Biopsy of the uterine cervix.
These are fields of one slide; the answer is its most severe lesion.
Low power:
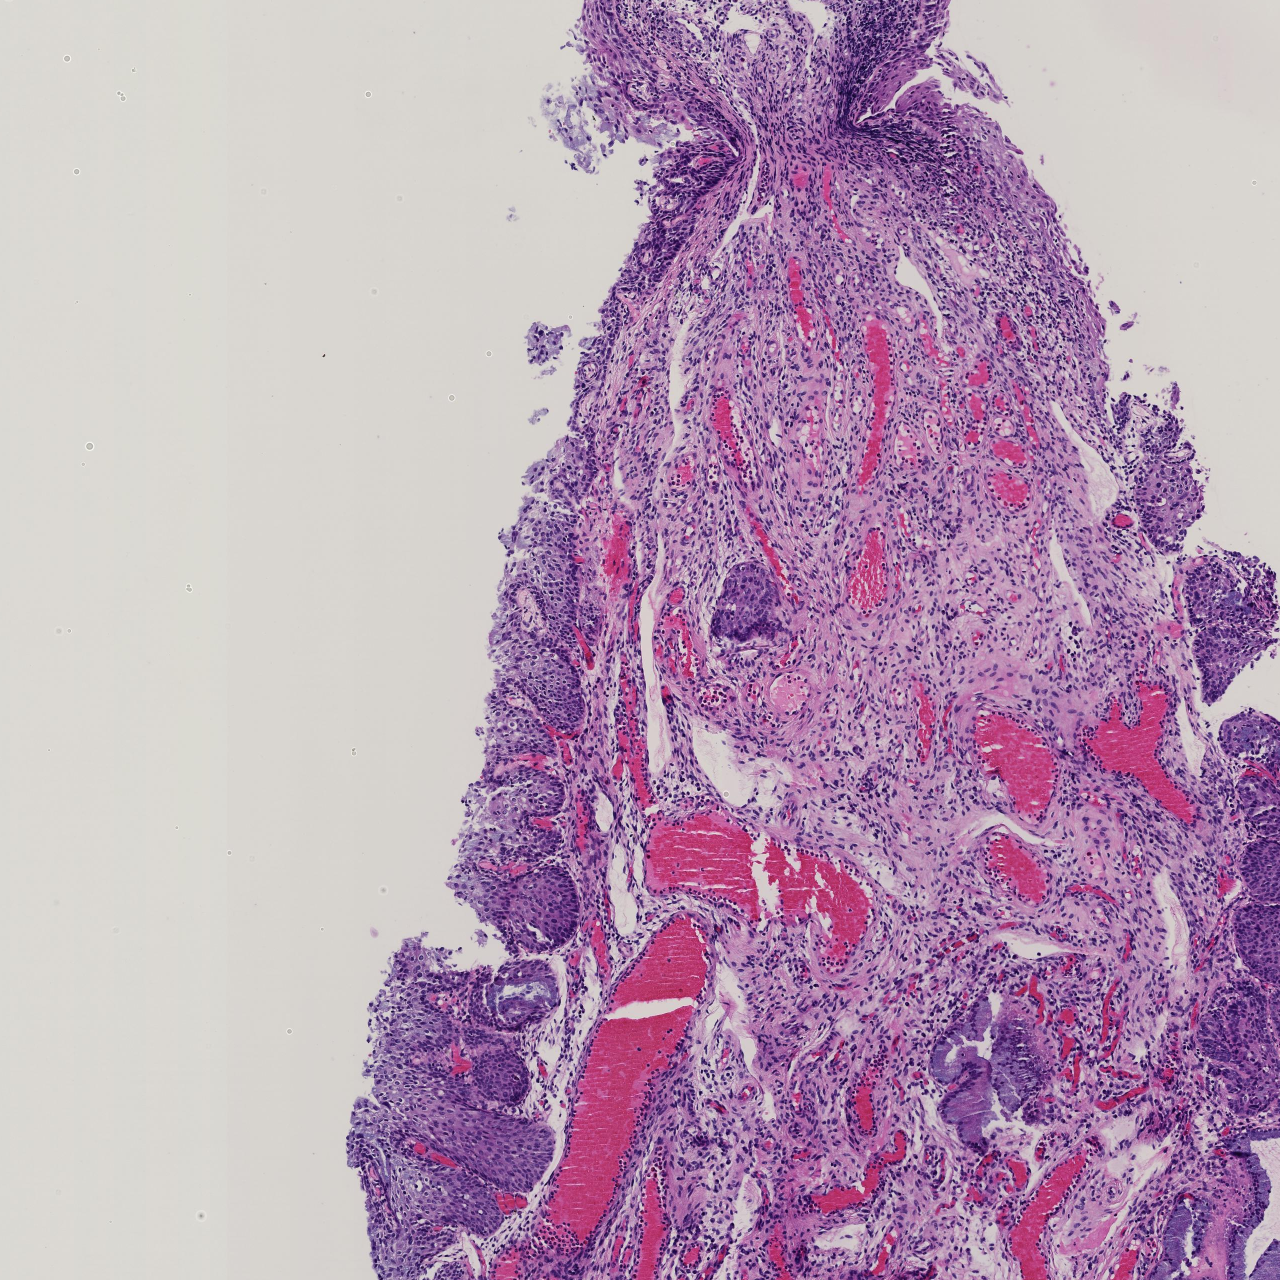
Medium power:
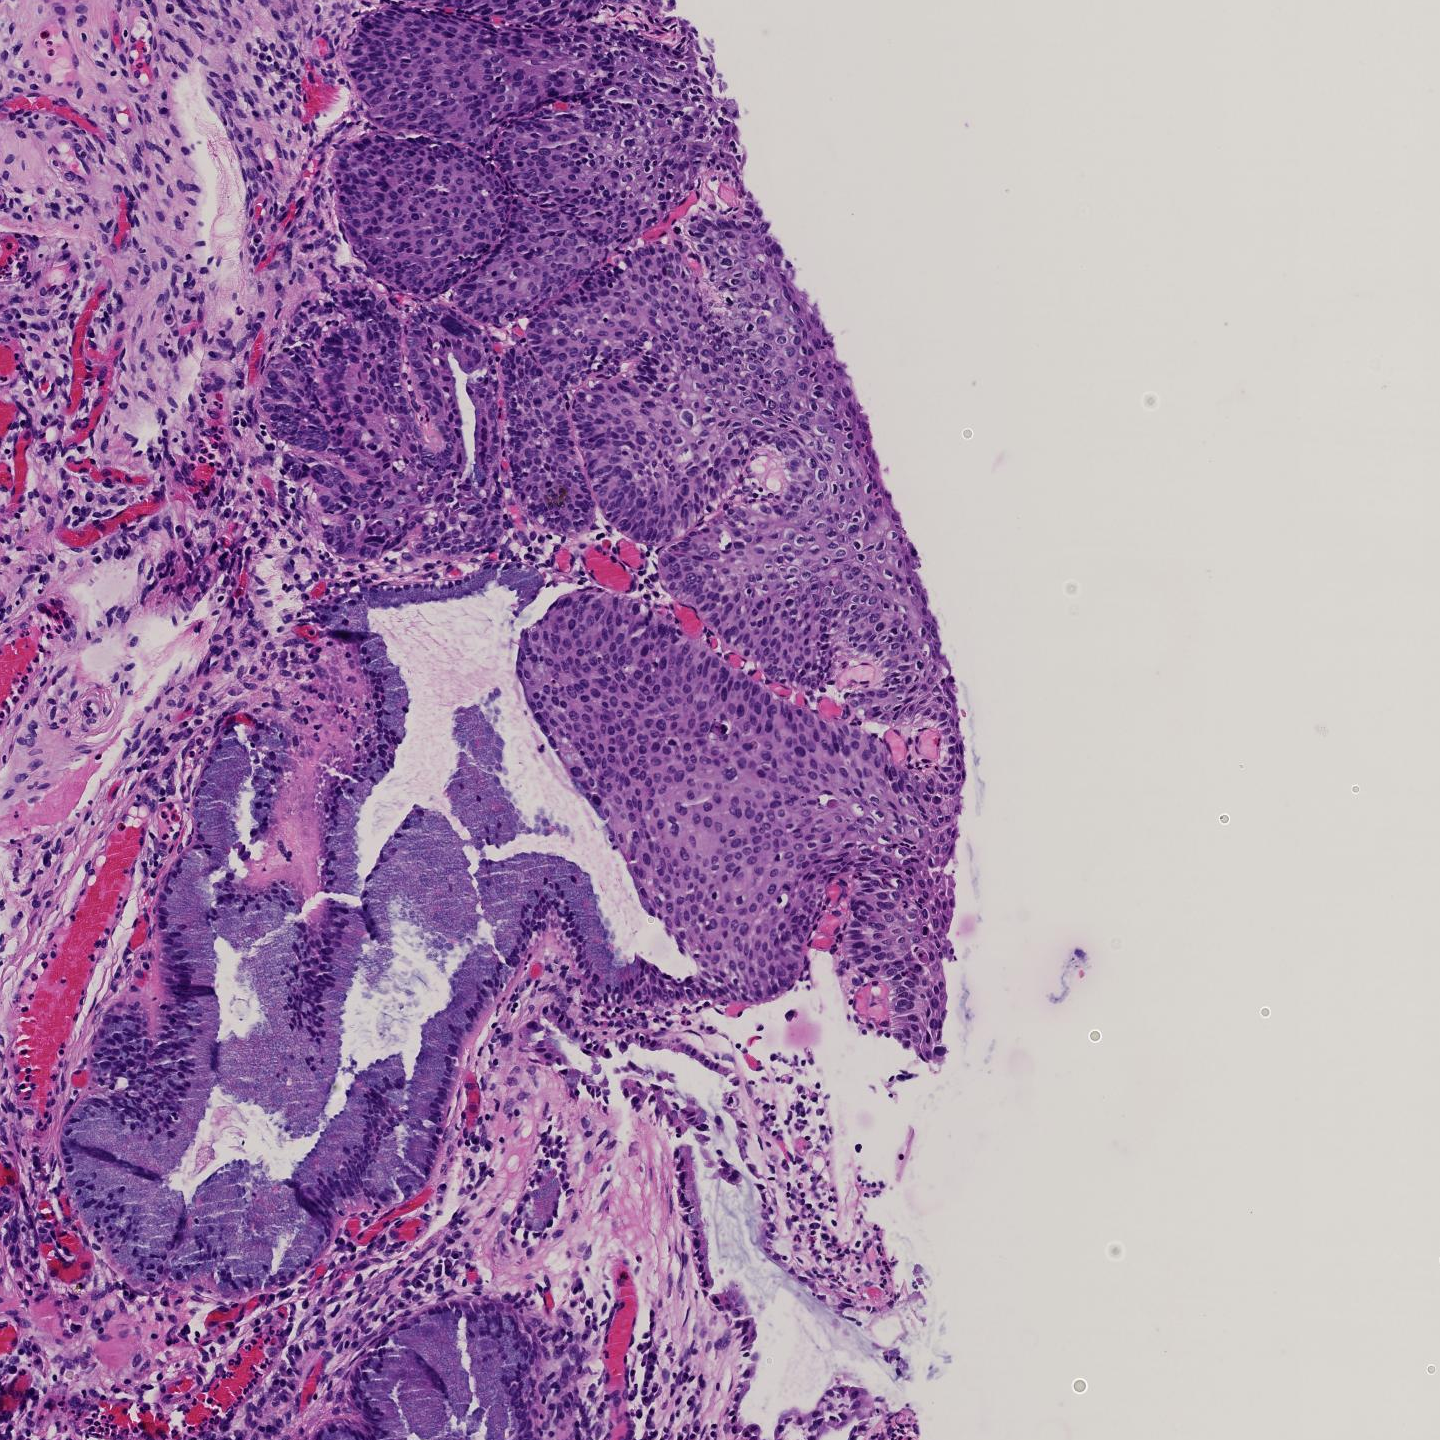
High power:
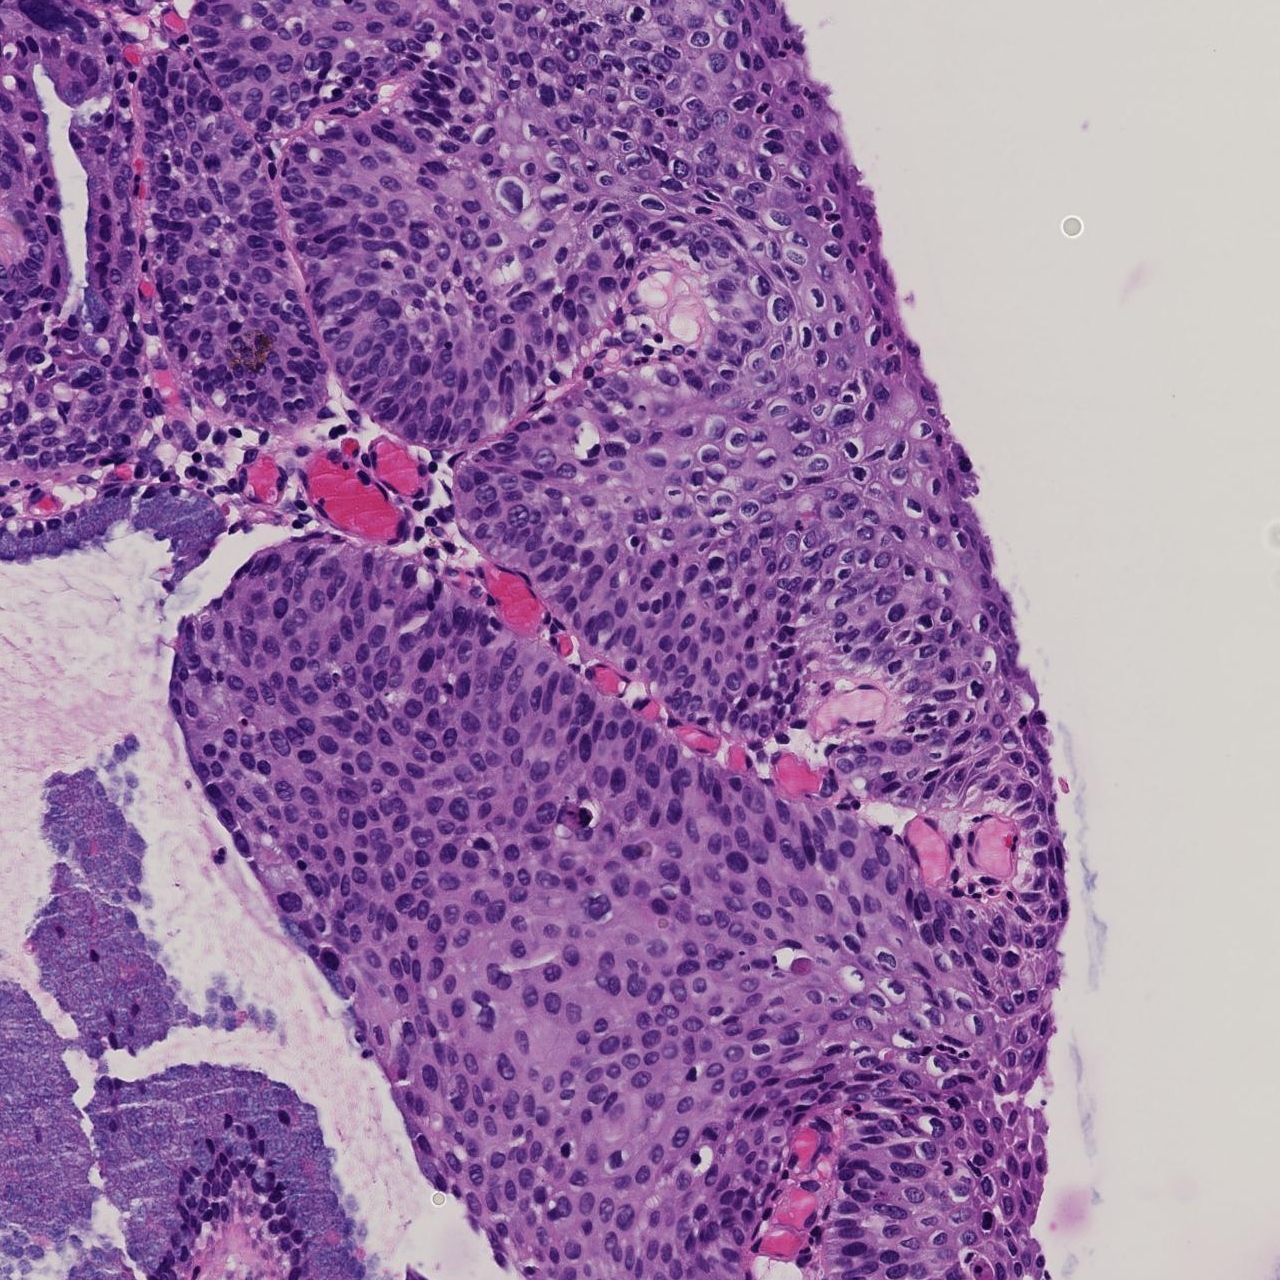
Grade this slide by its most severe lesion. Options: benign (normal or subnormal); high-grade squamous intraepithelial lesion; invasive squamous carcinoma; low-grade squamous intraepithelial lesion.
High-grade squamous intraepithelial lesion.